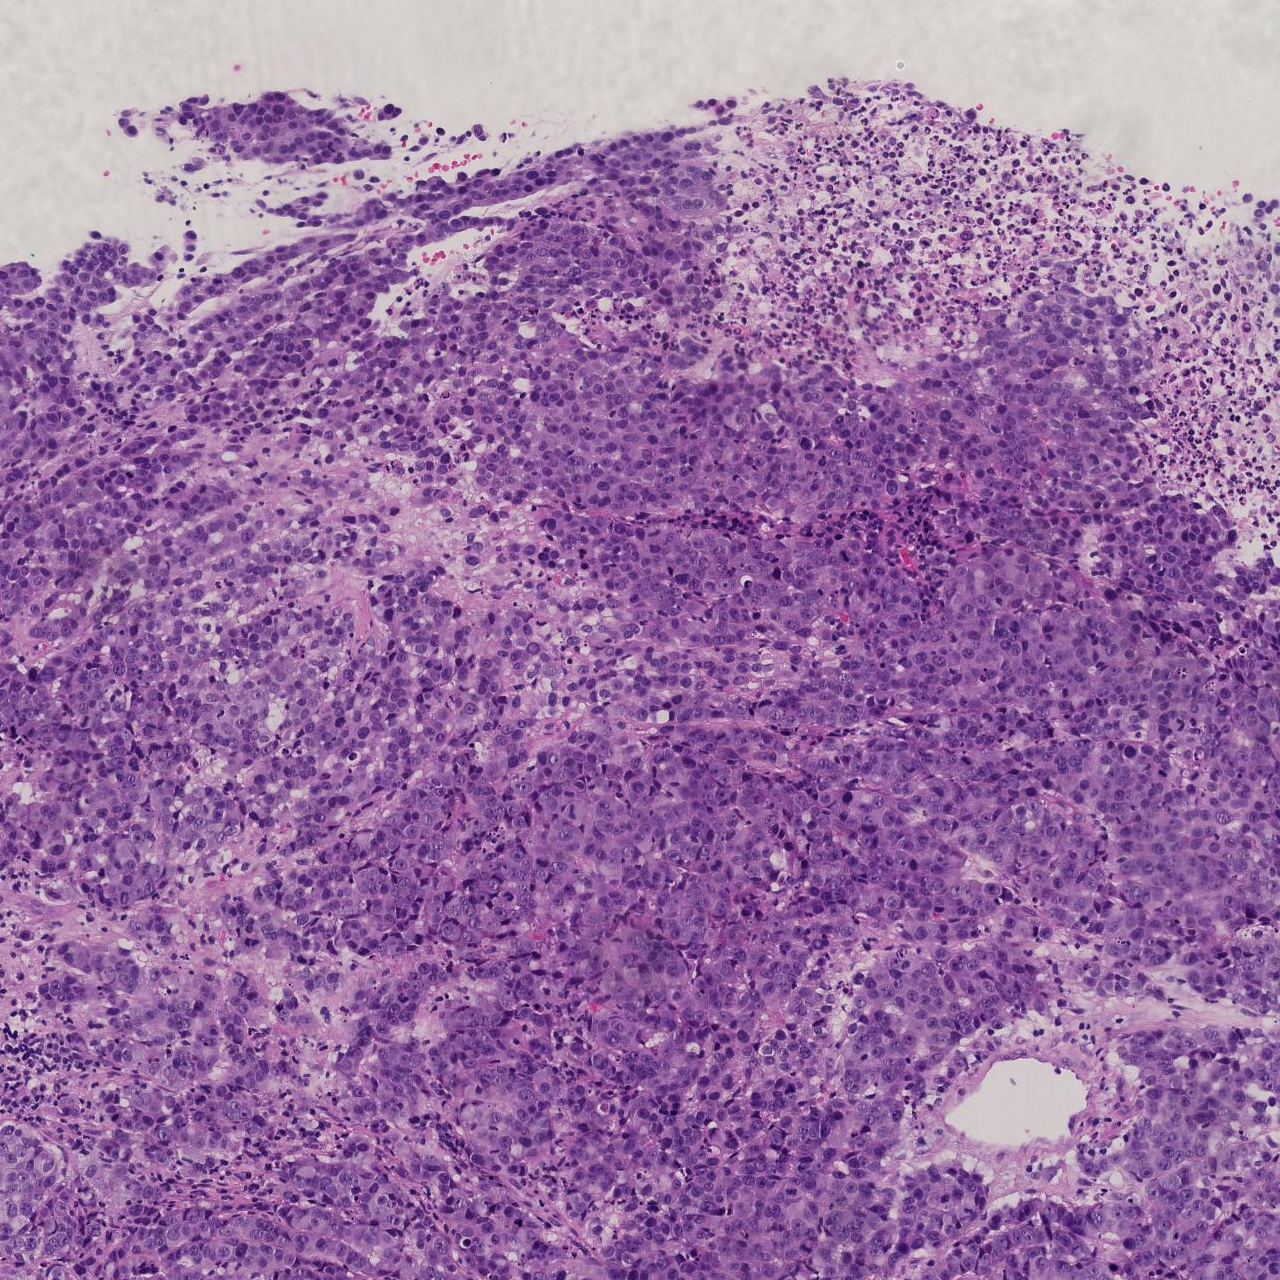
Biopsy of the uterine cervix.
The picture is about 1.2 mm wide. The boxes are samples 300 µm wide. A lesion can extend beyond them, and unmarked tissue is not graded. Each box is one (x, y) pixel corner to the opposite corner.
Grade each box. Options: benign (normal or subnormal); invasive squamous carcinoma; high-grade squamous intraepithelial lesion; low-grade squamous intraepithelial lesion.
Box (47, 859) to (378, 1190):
Invasive squamous carcinoma.
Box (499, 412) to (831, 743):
Invasive squamous carcinoma.